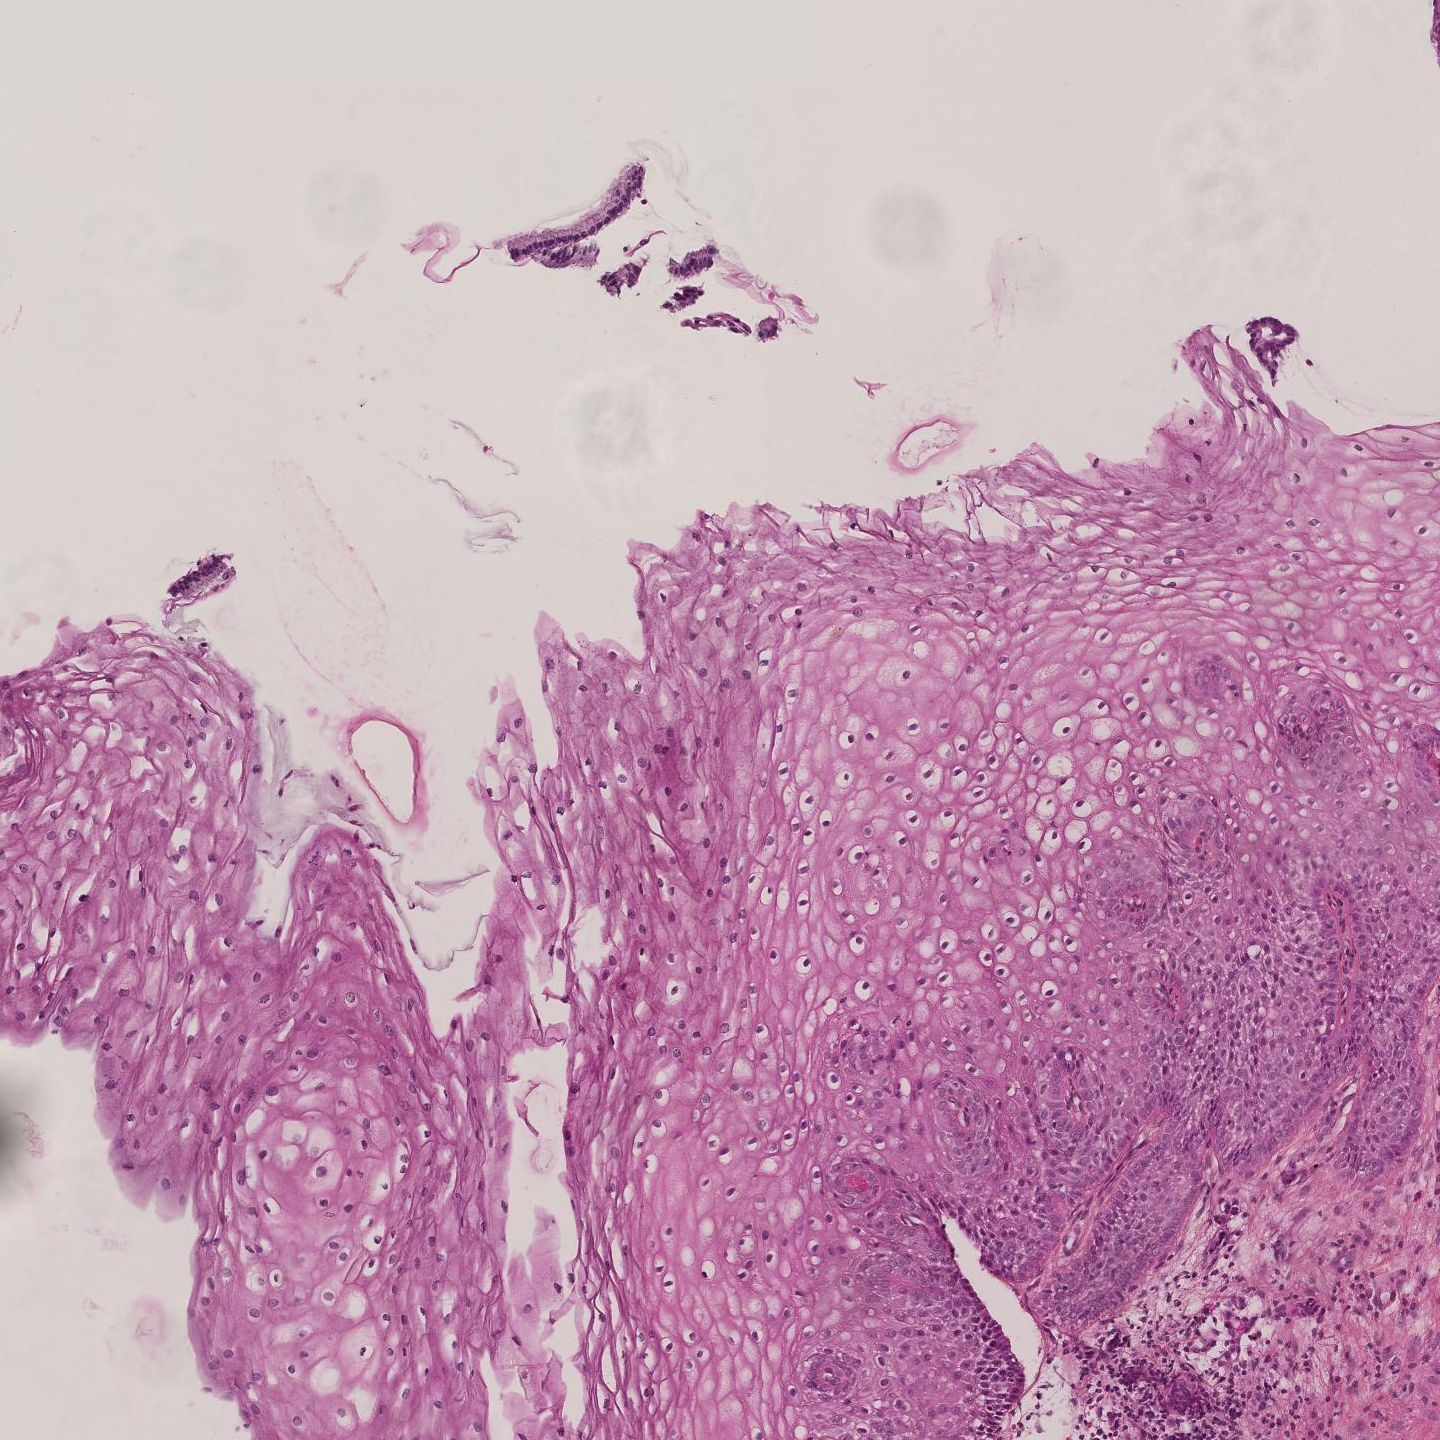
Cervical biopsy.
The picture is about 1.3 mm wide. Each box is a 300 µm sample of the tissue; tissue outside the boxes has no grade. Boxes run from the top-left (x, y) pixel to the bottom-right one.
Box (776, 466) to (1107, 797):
Benign.